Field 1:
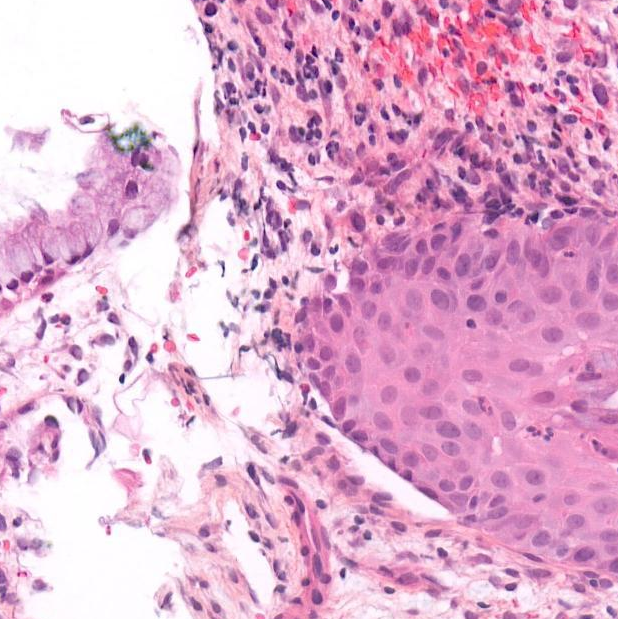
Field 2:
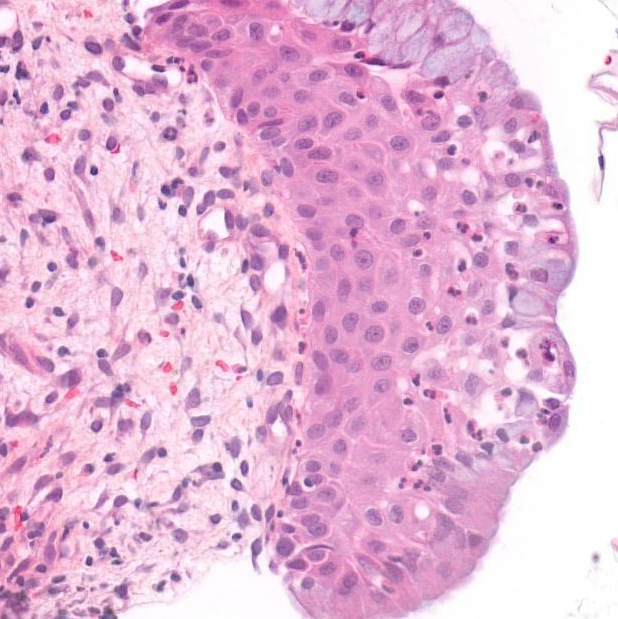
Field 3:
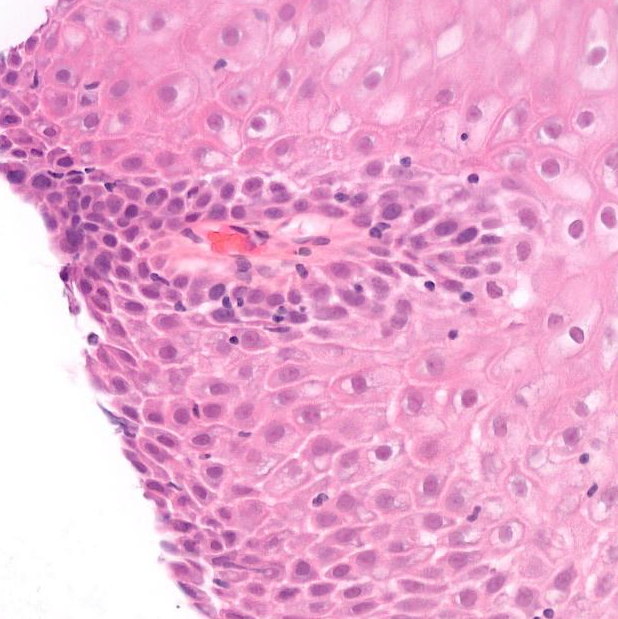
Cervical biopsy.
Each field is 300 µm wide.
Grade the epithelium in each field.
Field 1: benign.
Field 2: benign.
Field 3: benign.